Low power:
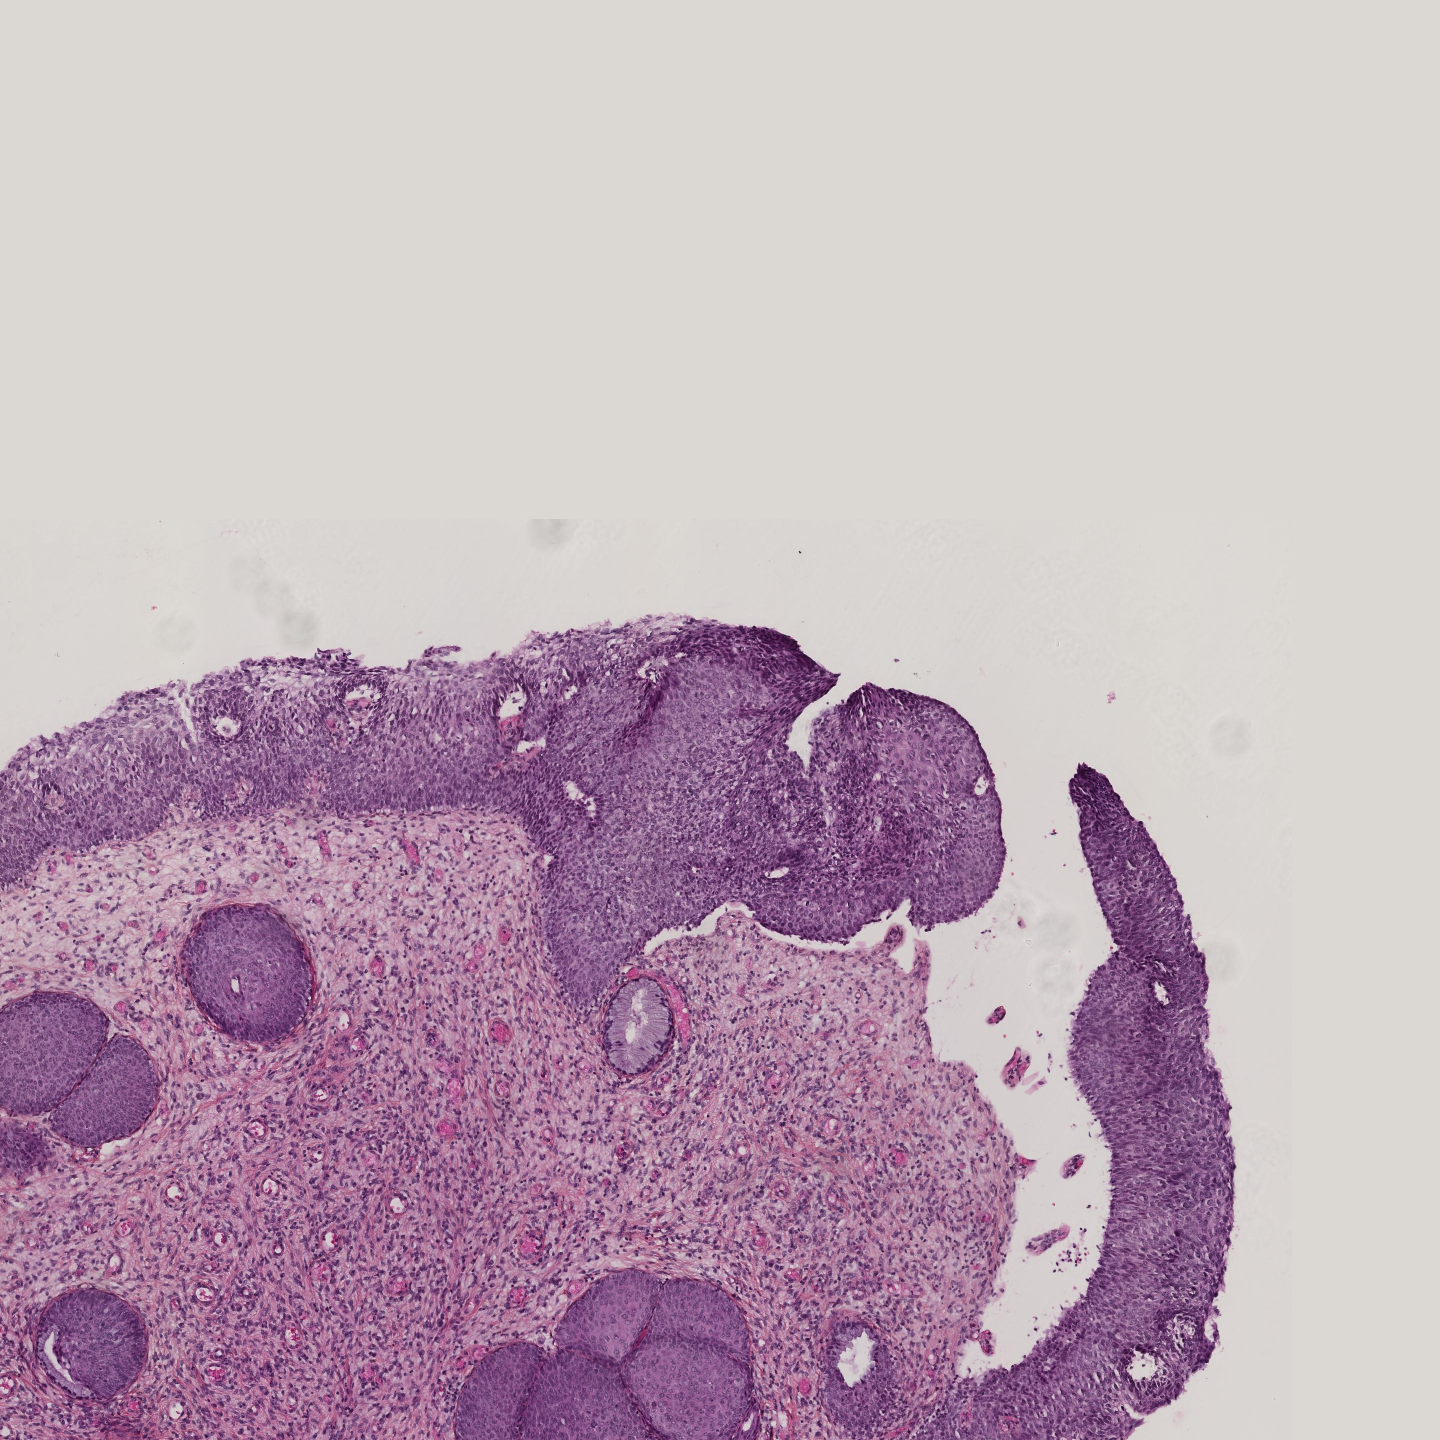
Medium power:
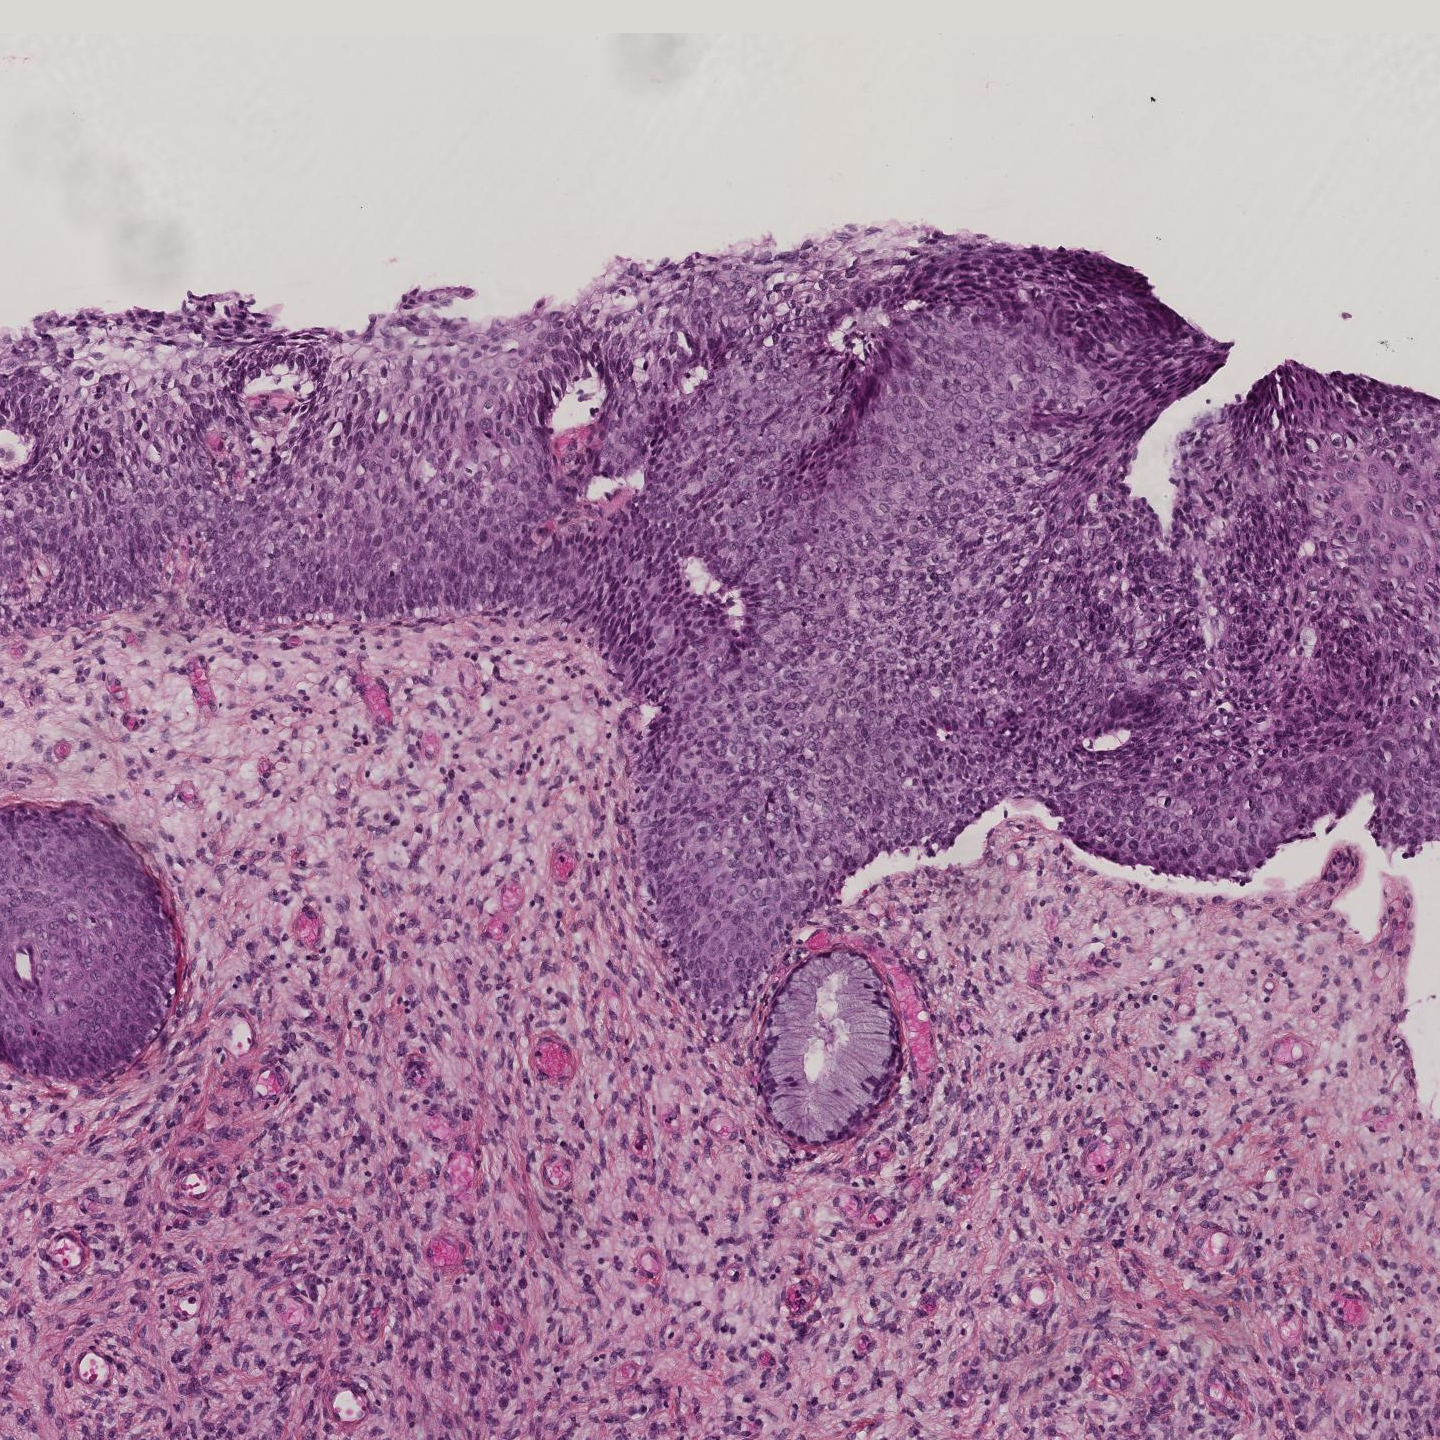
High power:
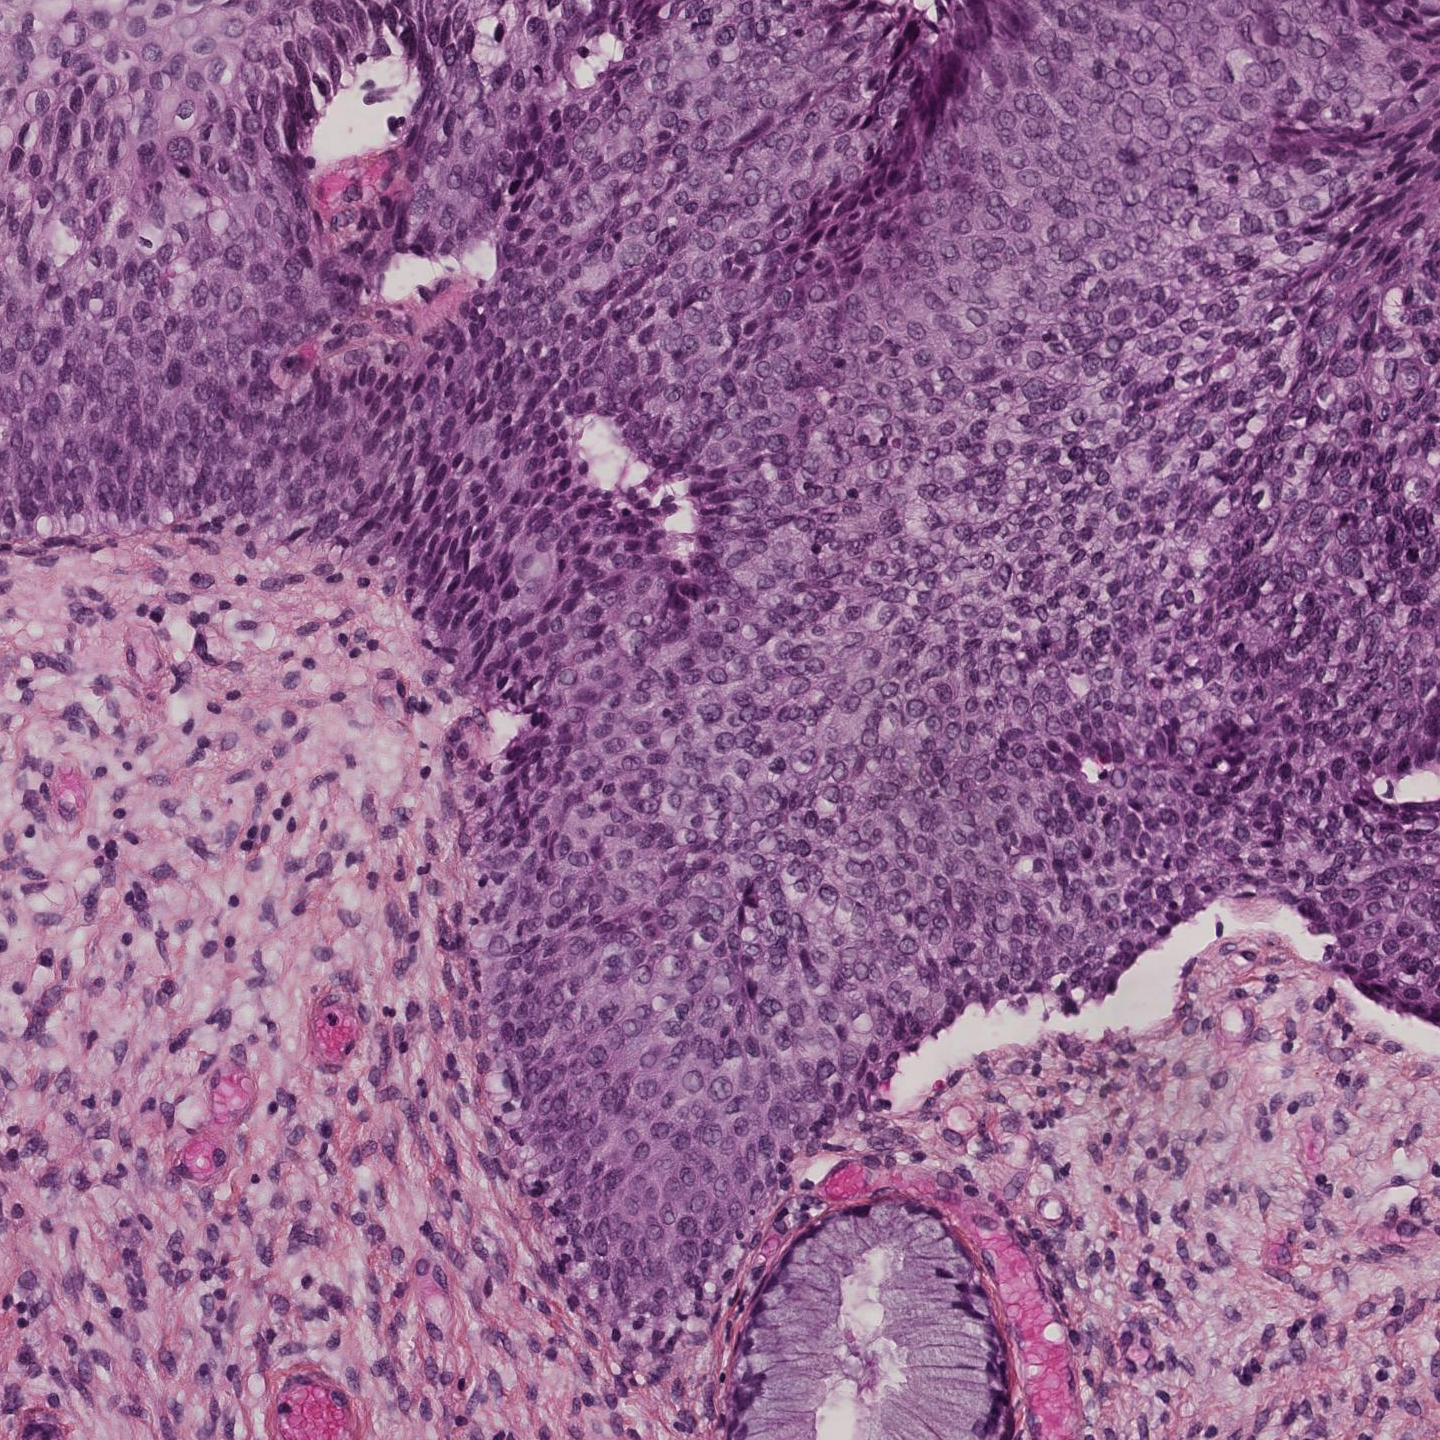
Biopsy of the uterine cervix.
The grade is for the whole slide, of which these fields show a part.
Most severe finding on the slide: high-grade squamous intraepithelial lesion.